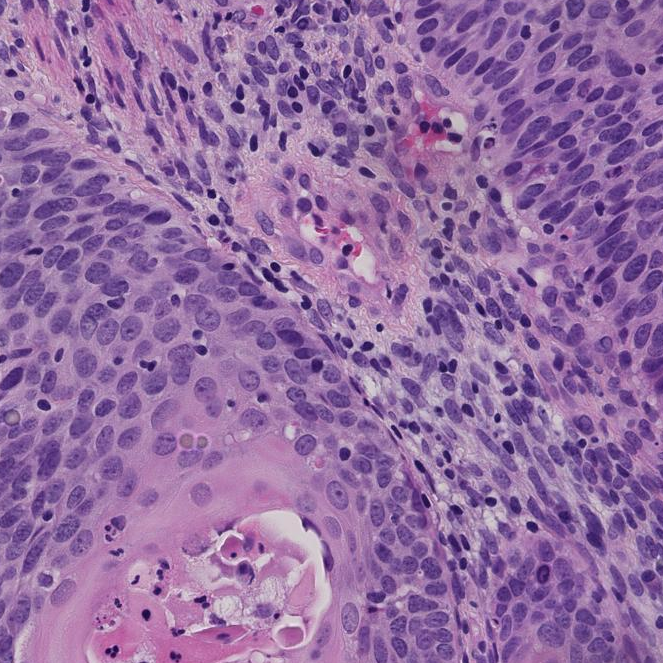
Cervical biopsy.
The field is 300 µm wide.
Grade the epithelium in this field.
Invasive cancer (squamous carcinoma).